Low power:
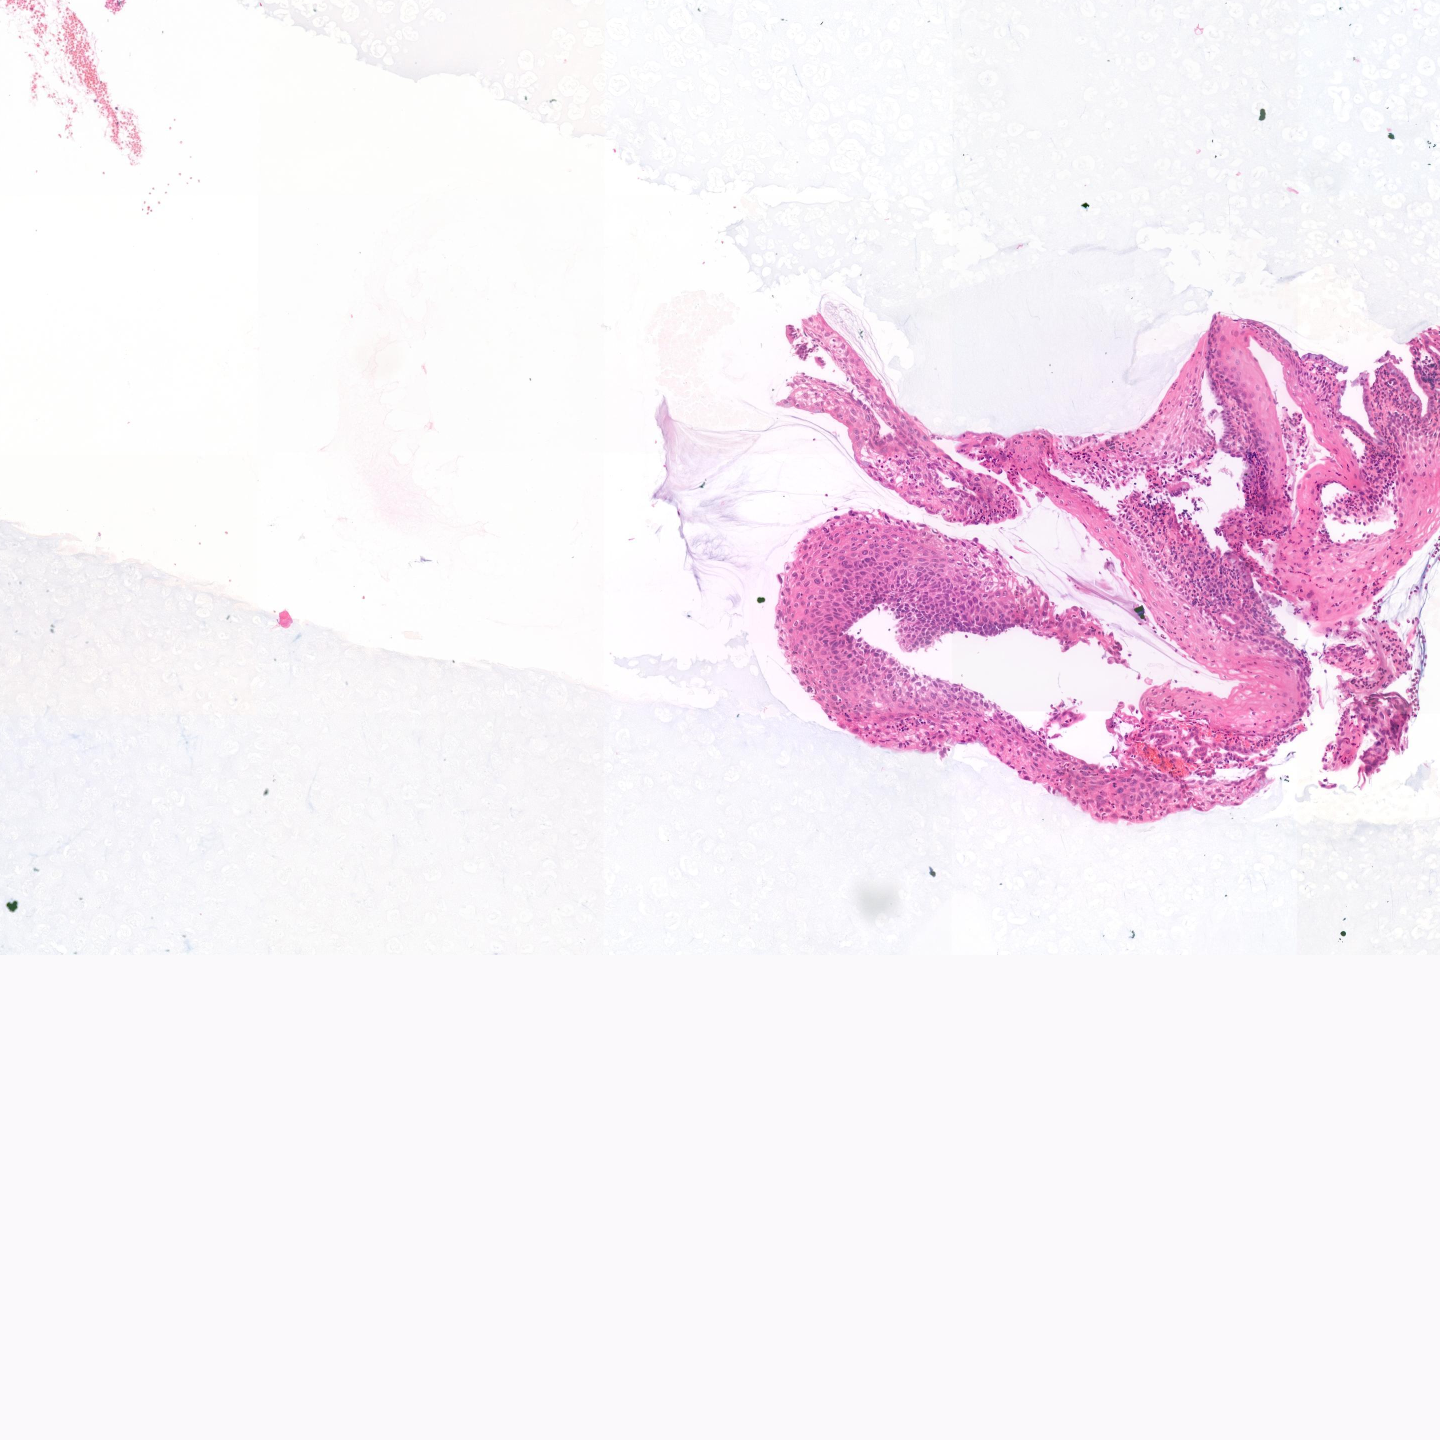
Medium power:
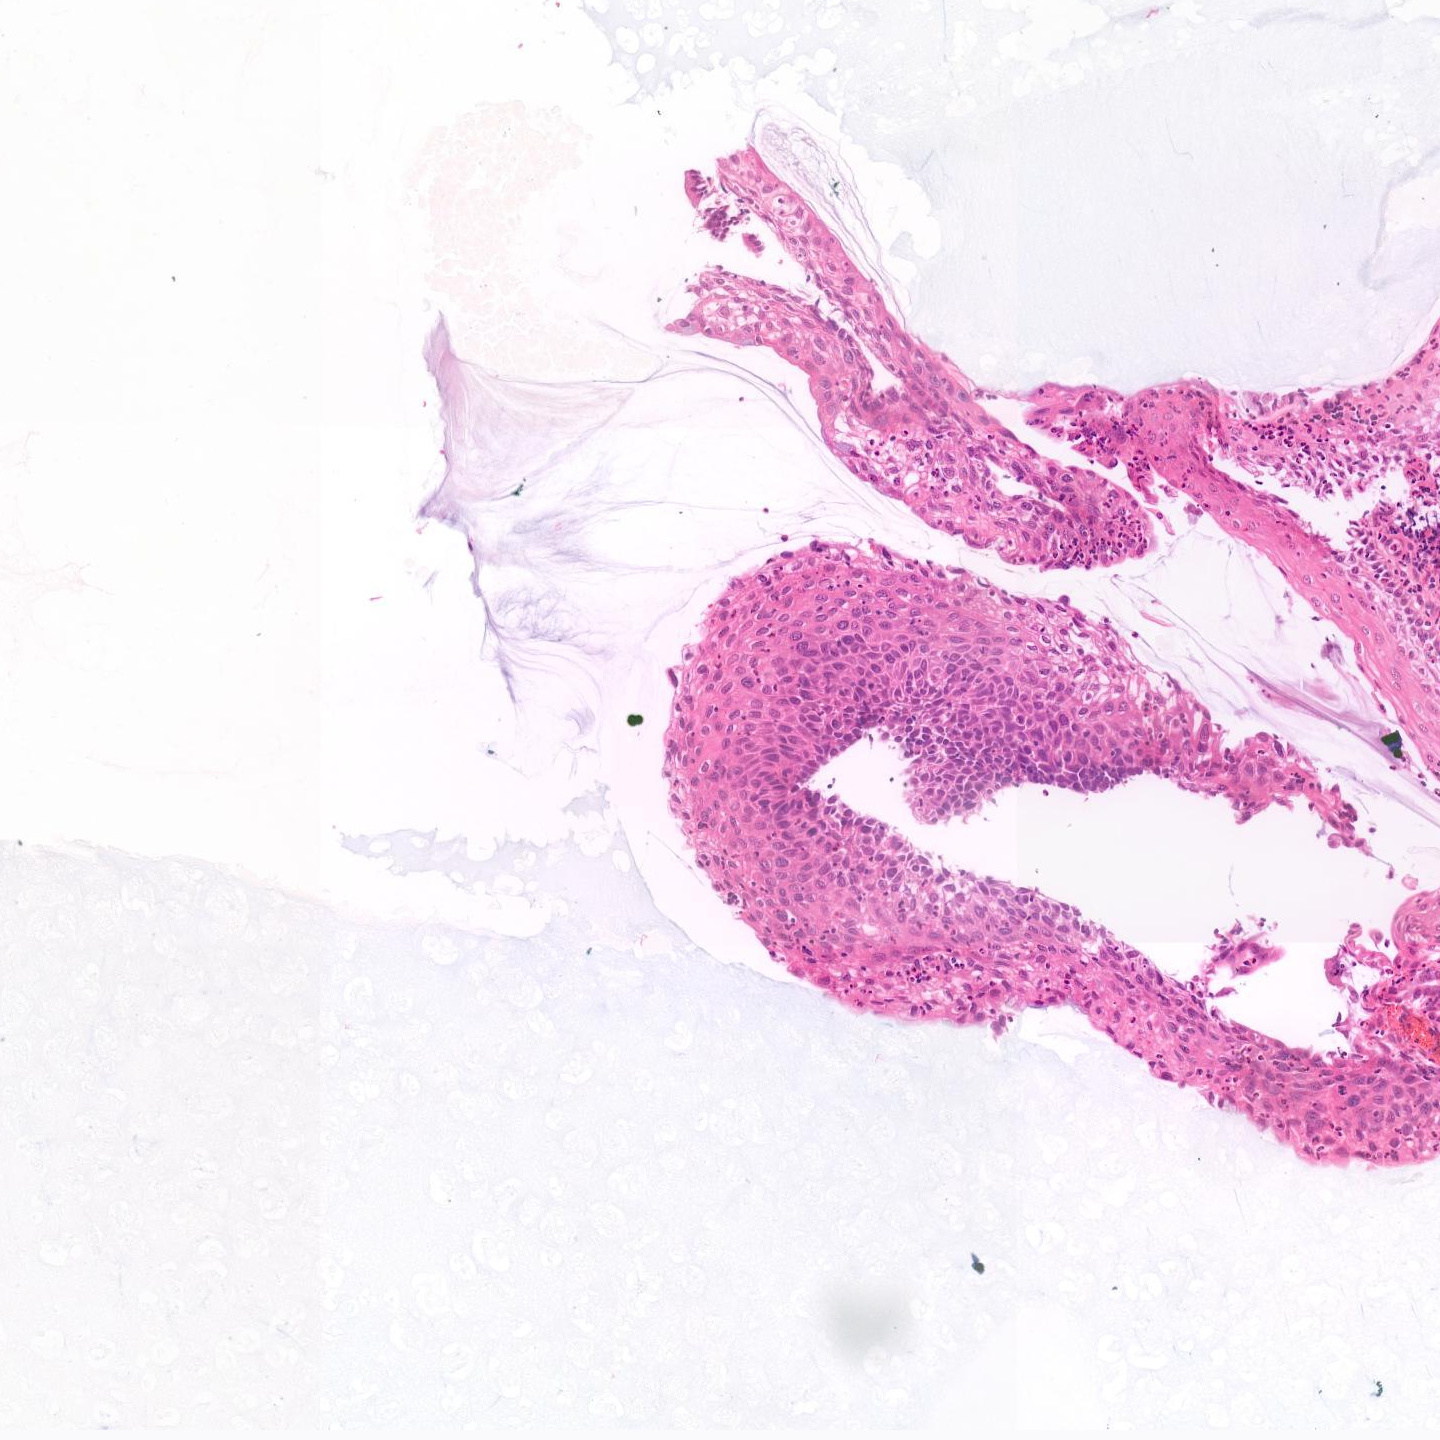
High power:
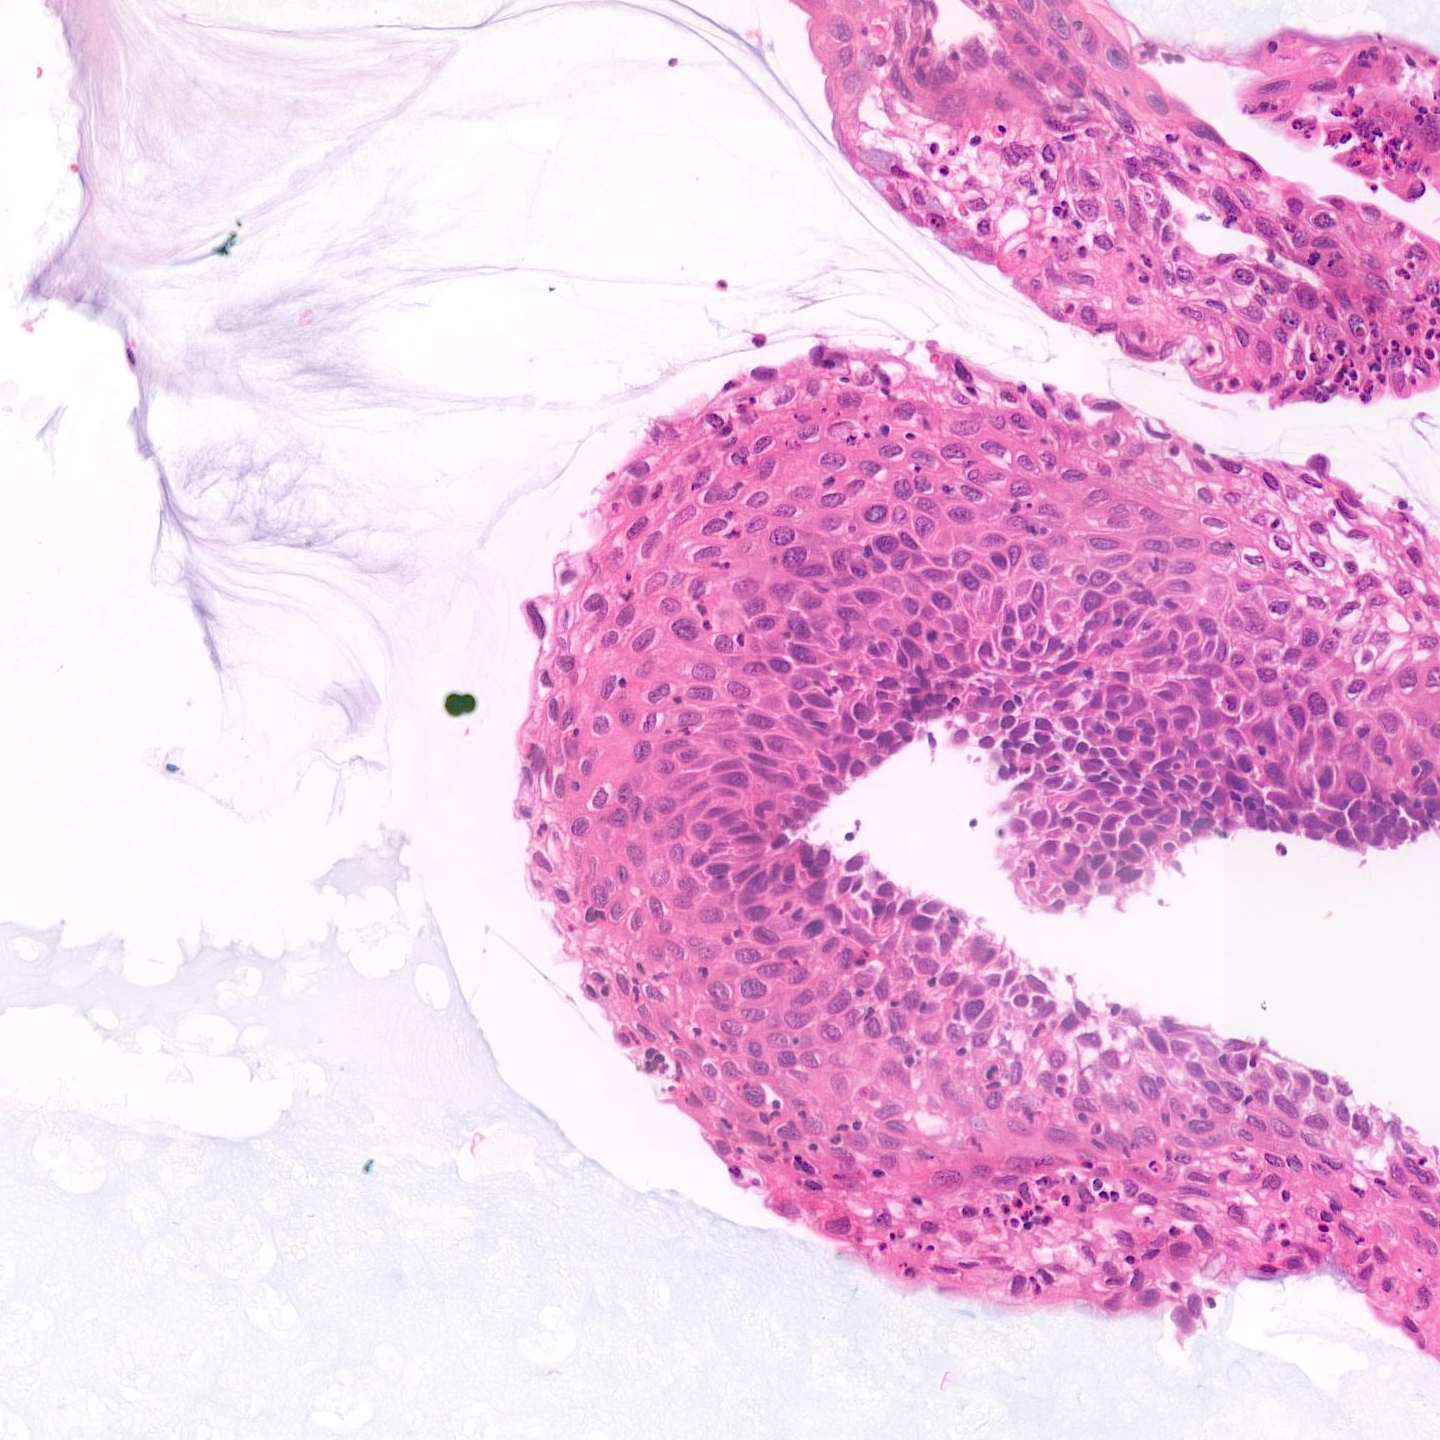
Biopsy of the uterine cervix.
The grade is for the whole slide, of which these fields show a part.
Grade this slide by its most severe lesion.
High-grade squamous intraepithelial lesion.